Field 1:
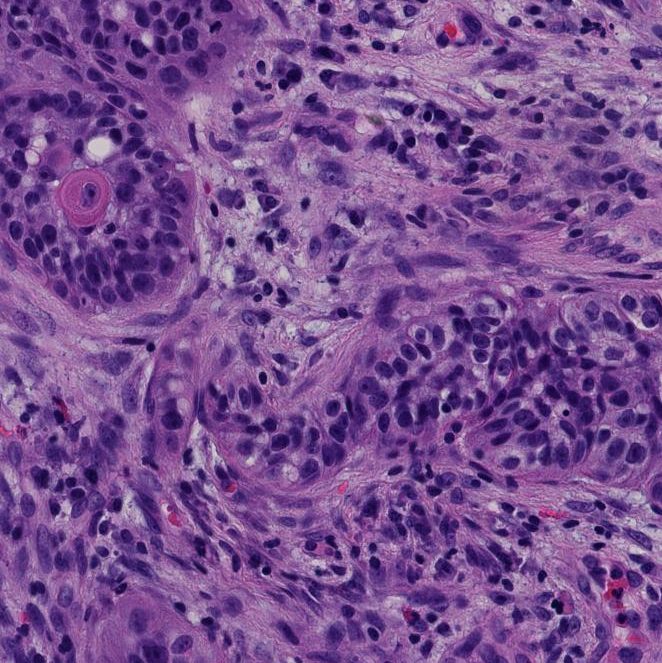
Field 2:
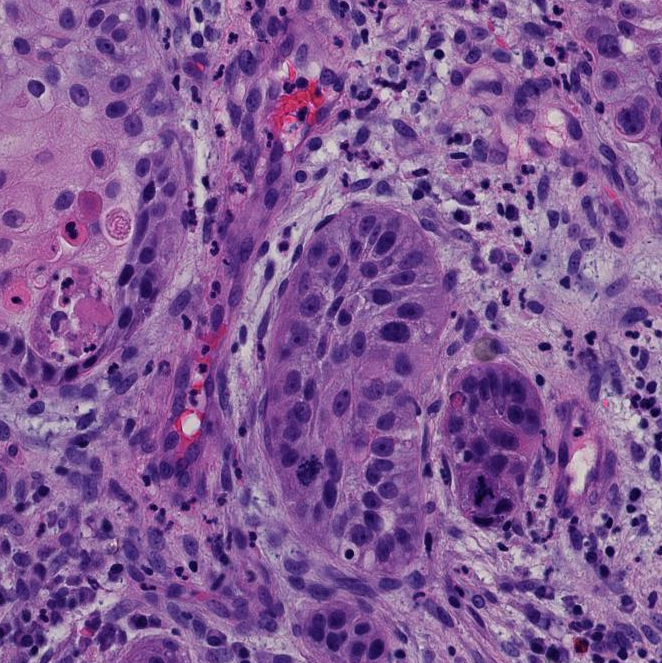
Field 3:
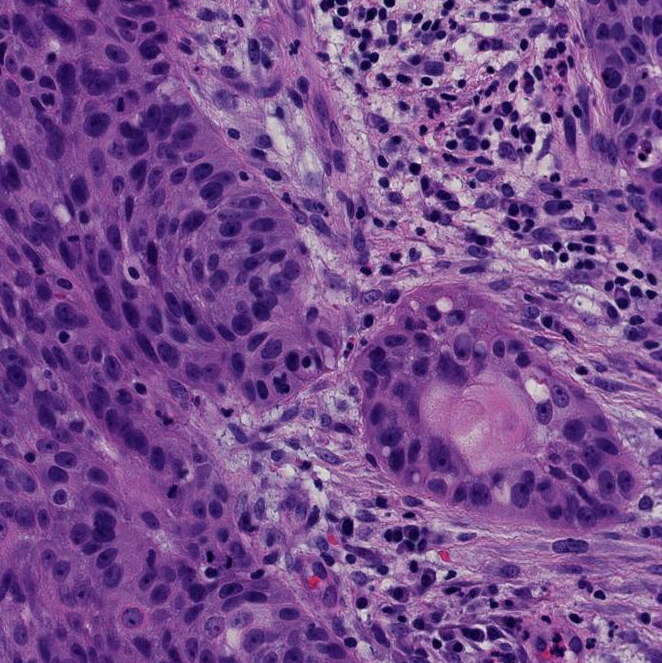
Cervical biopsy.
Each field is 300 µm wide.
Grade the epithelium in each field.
Field 1: invasive squamous carcinoma.
Field 2: invasive squamous carcinoma.
Field 3: invasive squamous carcinoma.